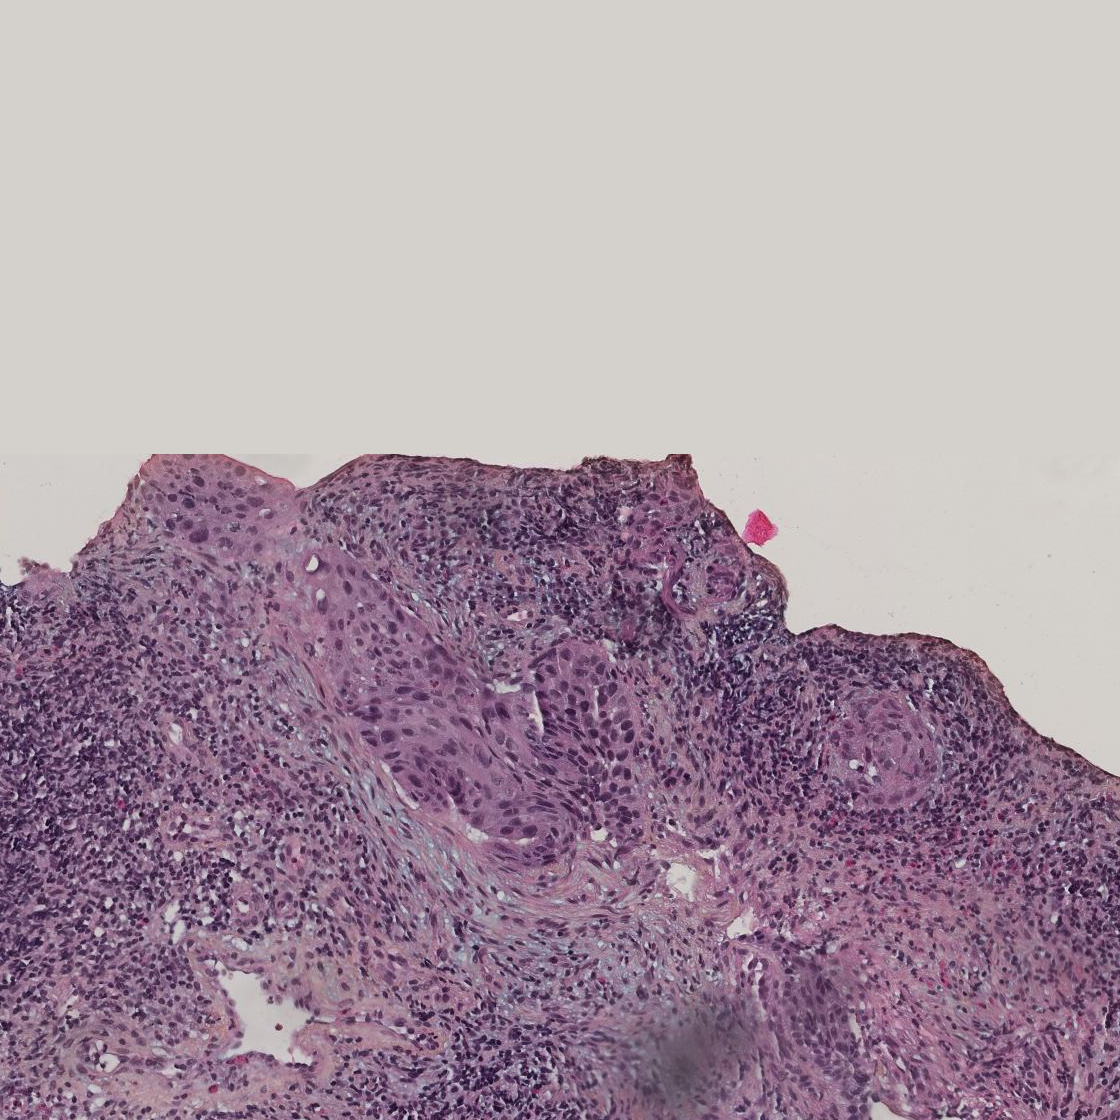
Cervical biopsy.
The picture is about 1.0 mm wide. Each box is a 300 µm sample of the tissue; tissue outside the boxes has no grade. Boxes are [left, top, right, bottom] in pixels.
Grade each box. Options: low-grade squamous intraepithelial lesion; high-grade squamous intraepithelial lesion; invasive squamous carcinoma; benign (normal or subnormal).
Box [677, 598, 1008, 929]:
Invasive squamous carcinoma.
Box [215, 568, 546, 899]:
Invasive squamous carcinoma.